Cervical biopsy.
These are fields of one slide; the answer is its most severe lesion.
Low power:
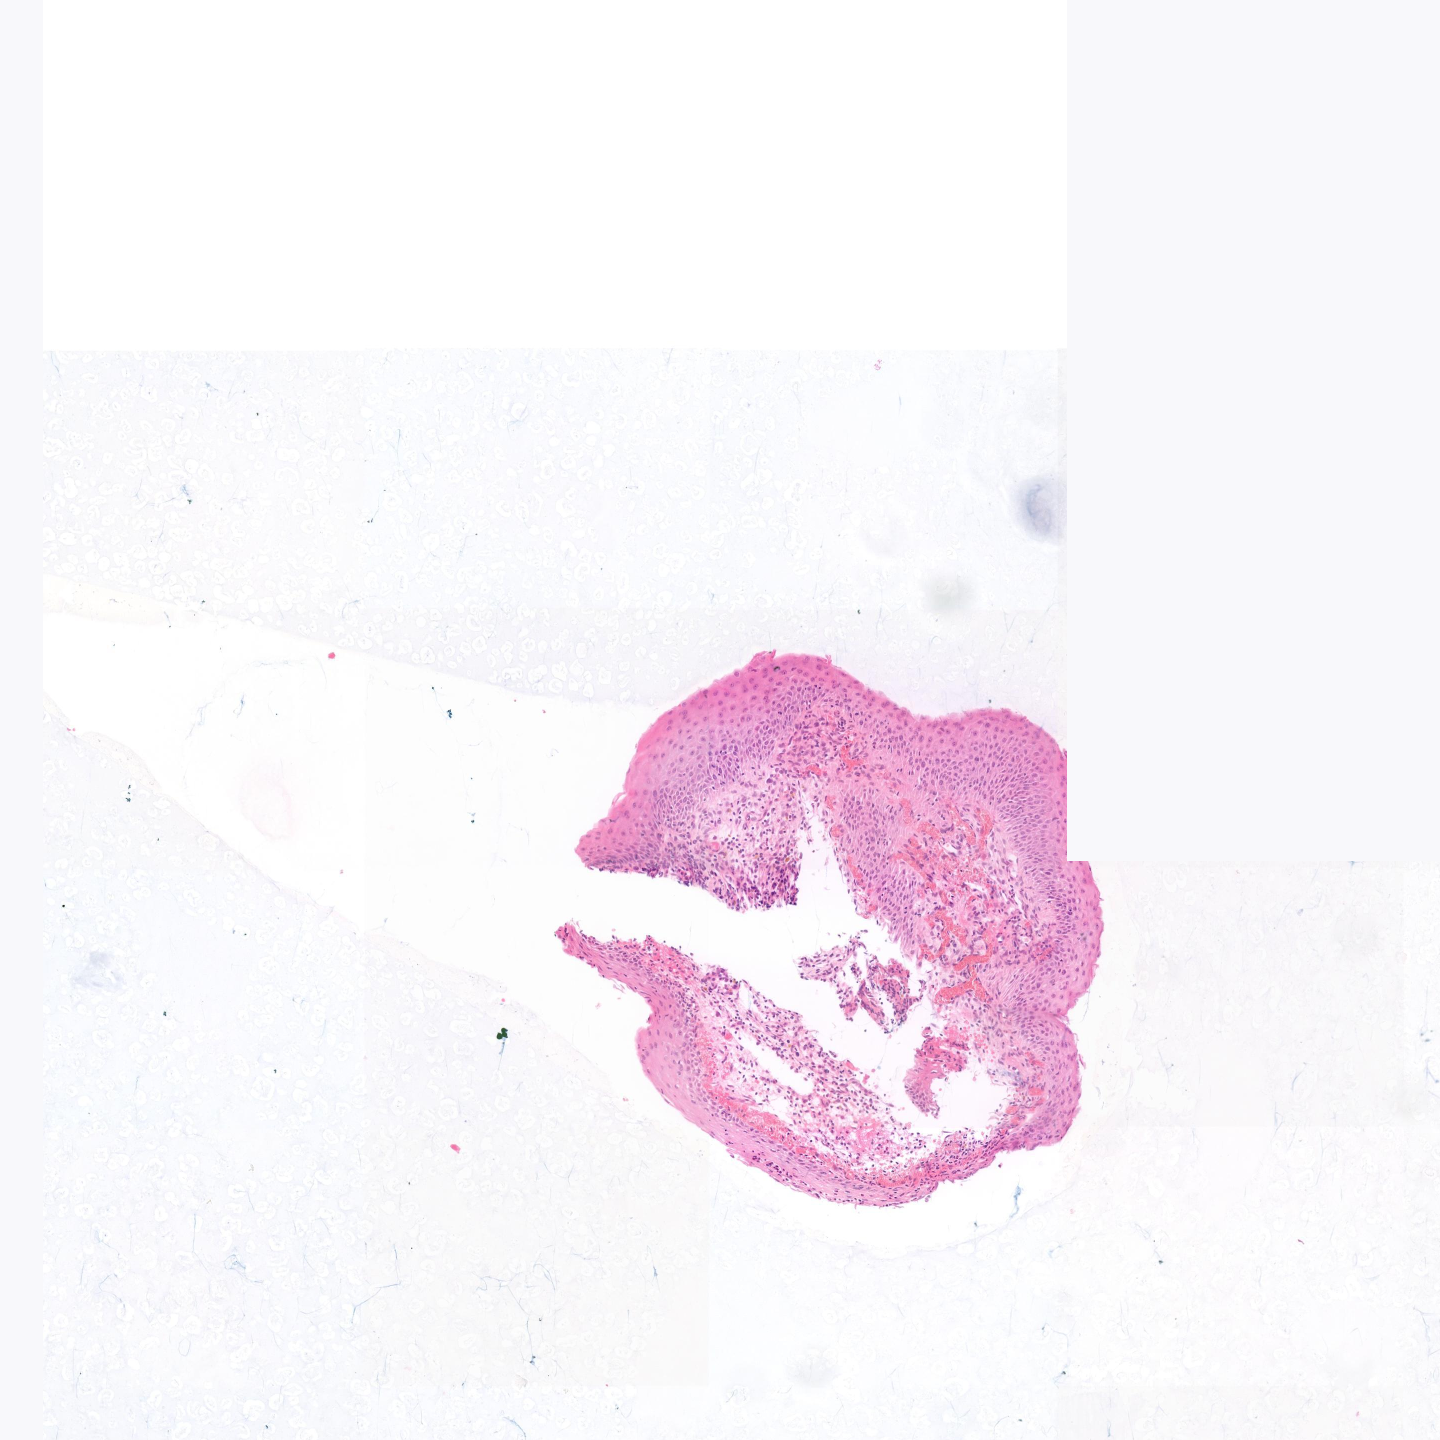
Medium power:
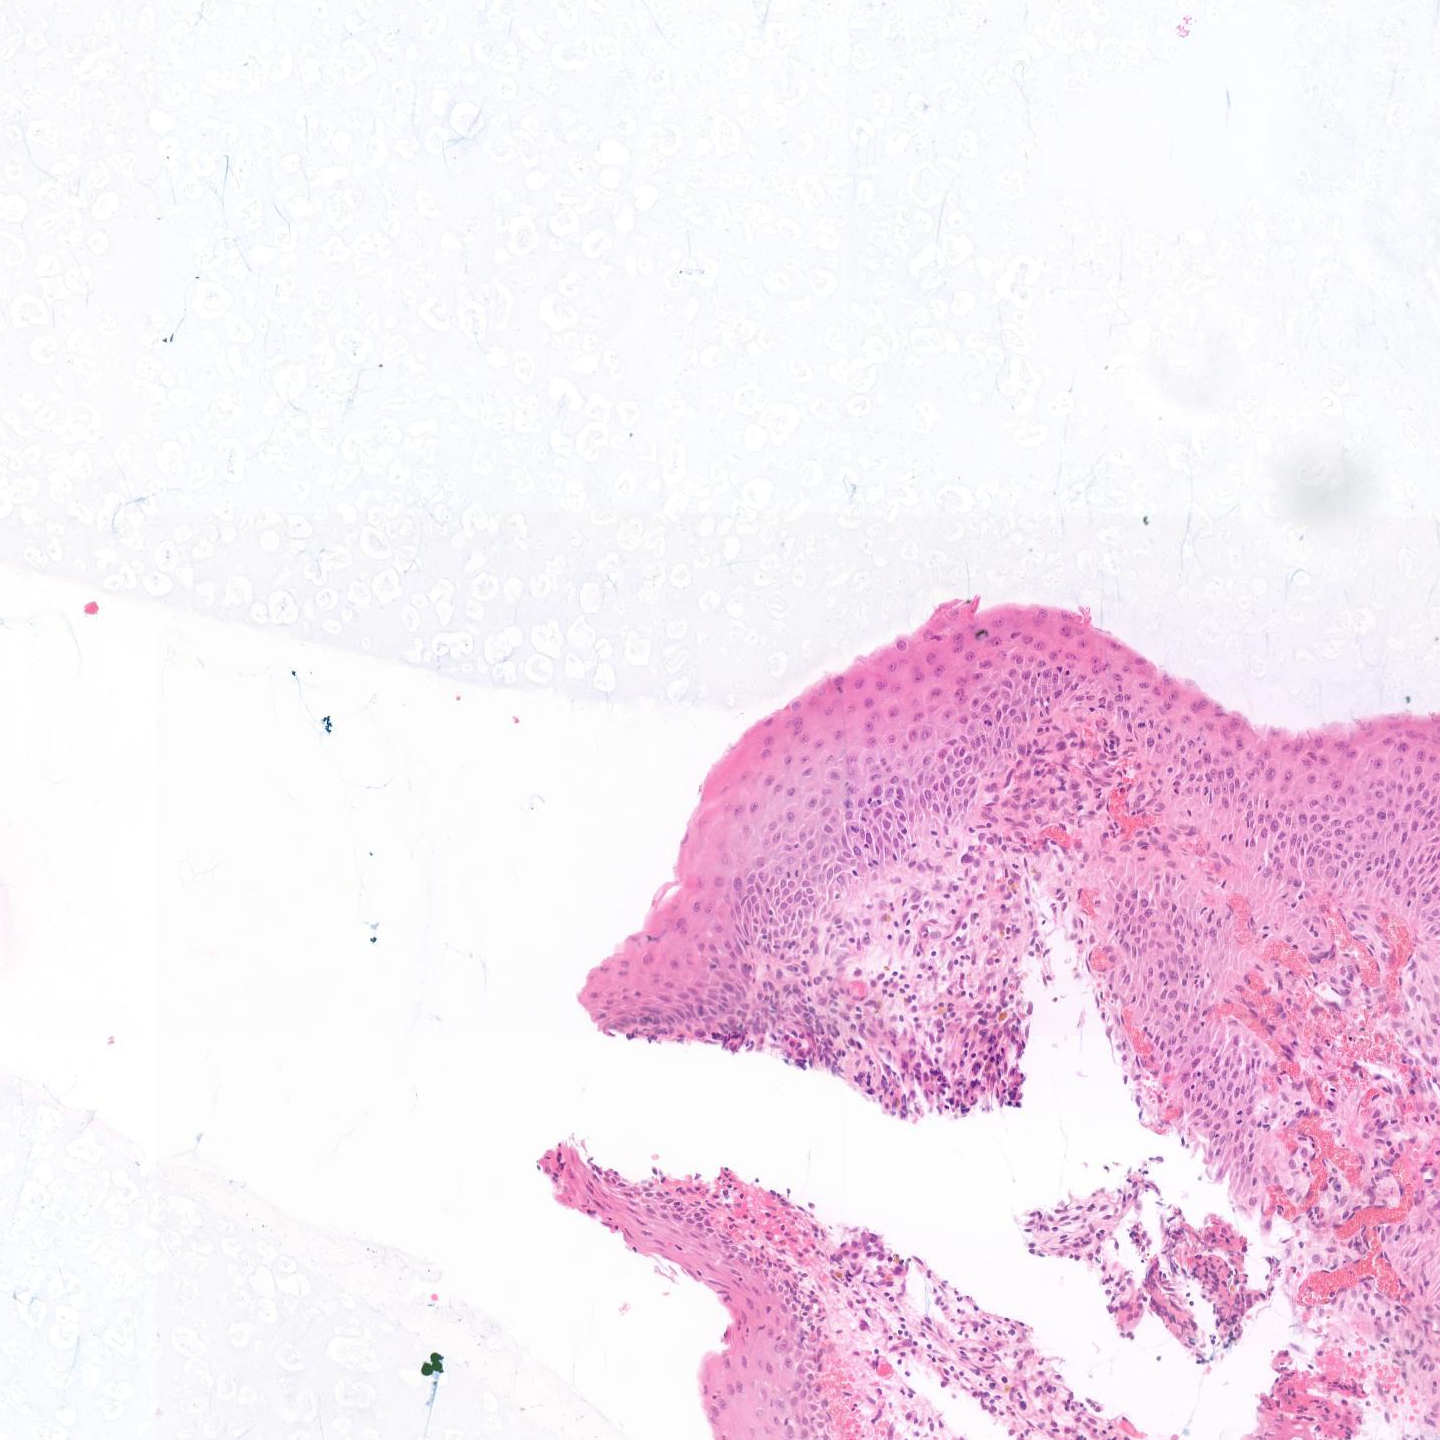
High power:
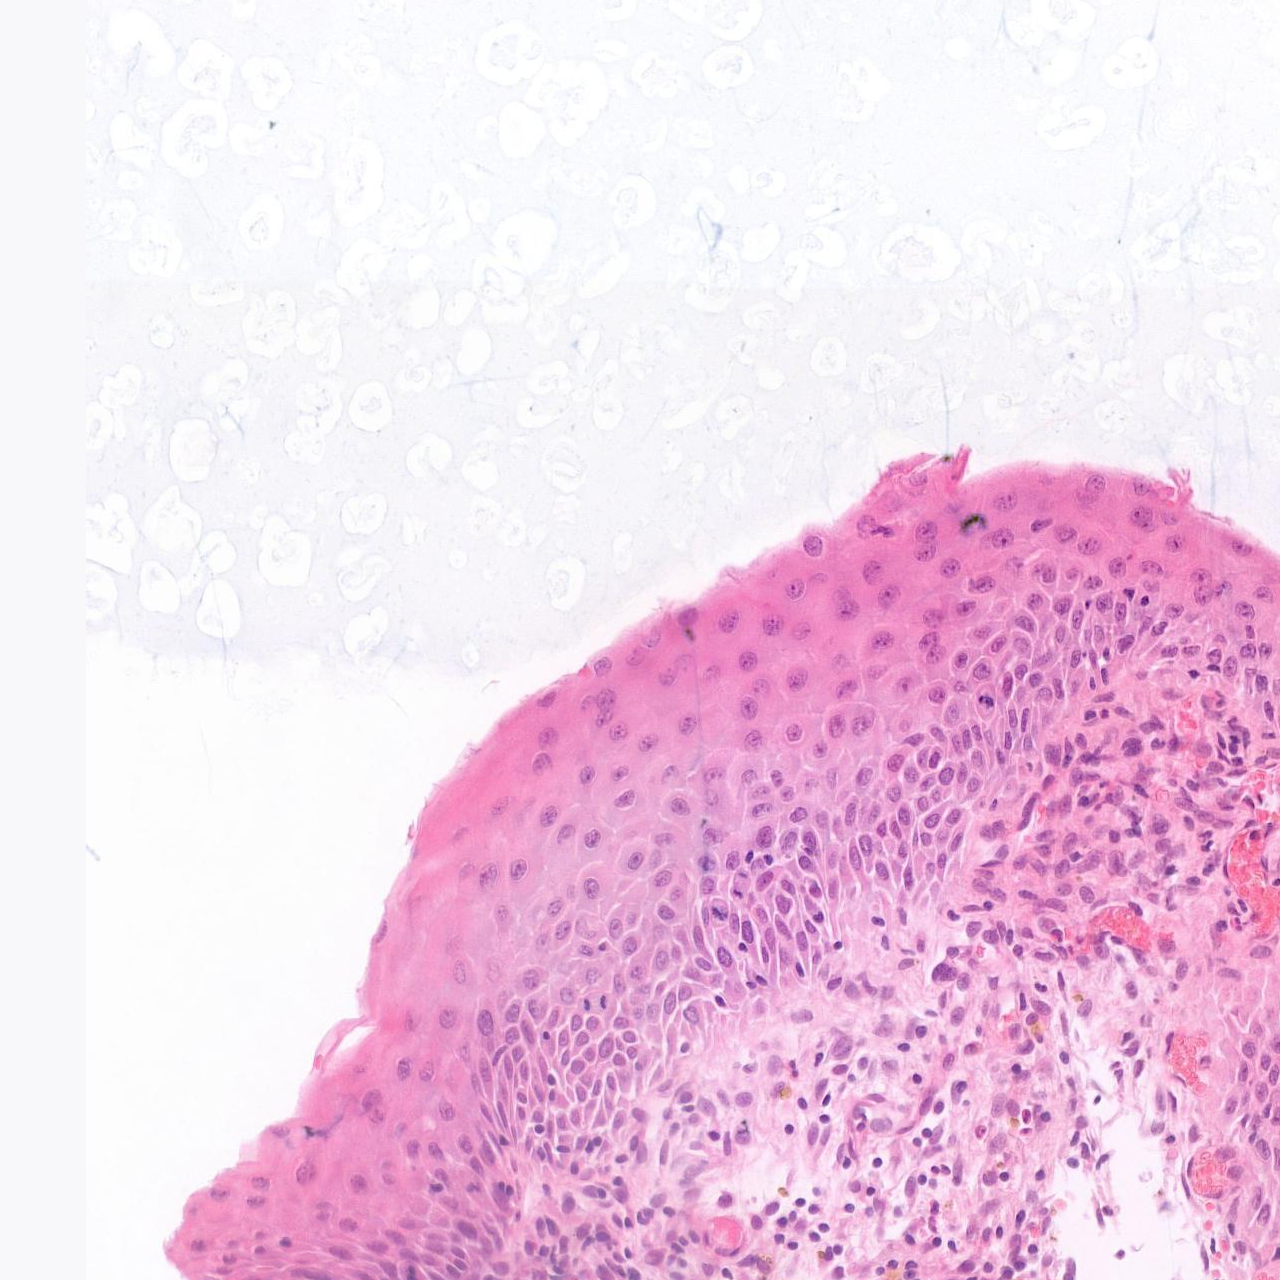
LSIL (low-grade squamous intraepithelial lesion).